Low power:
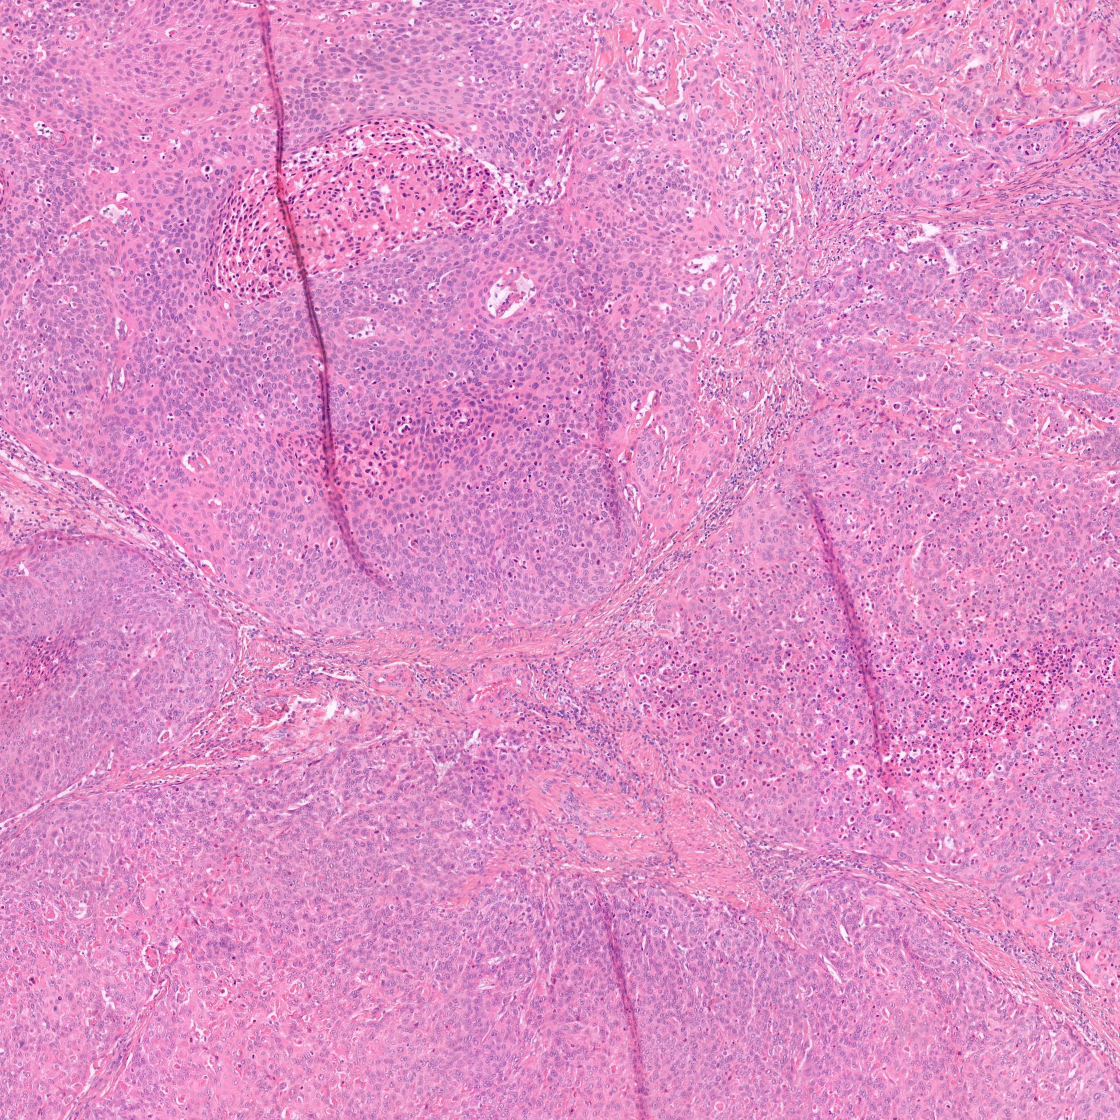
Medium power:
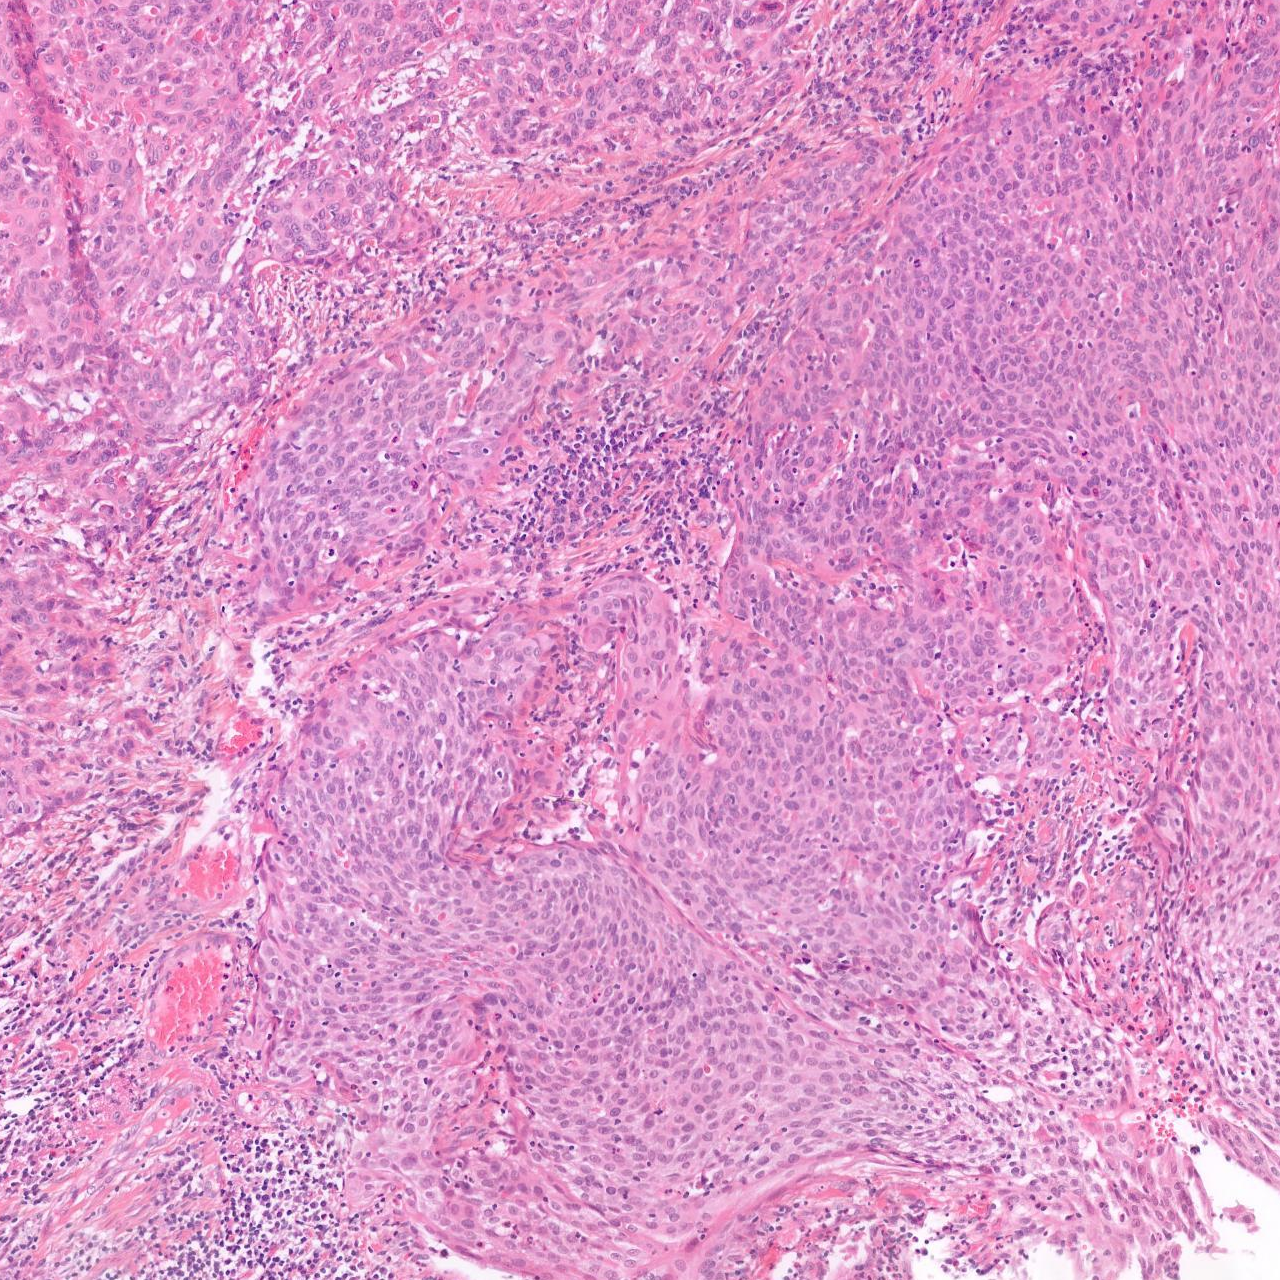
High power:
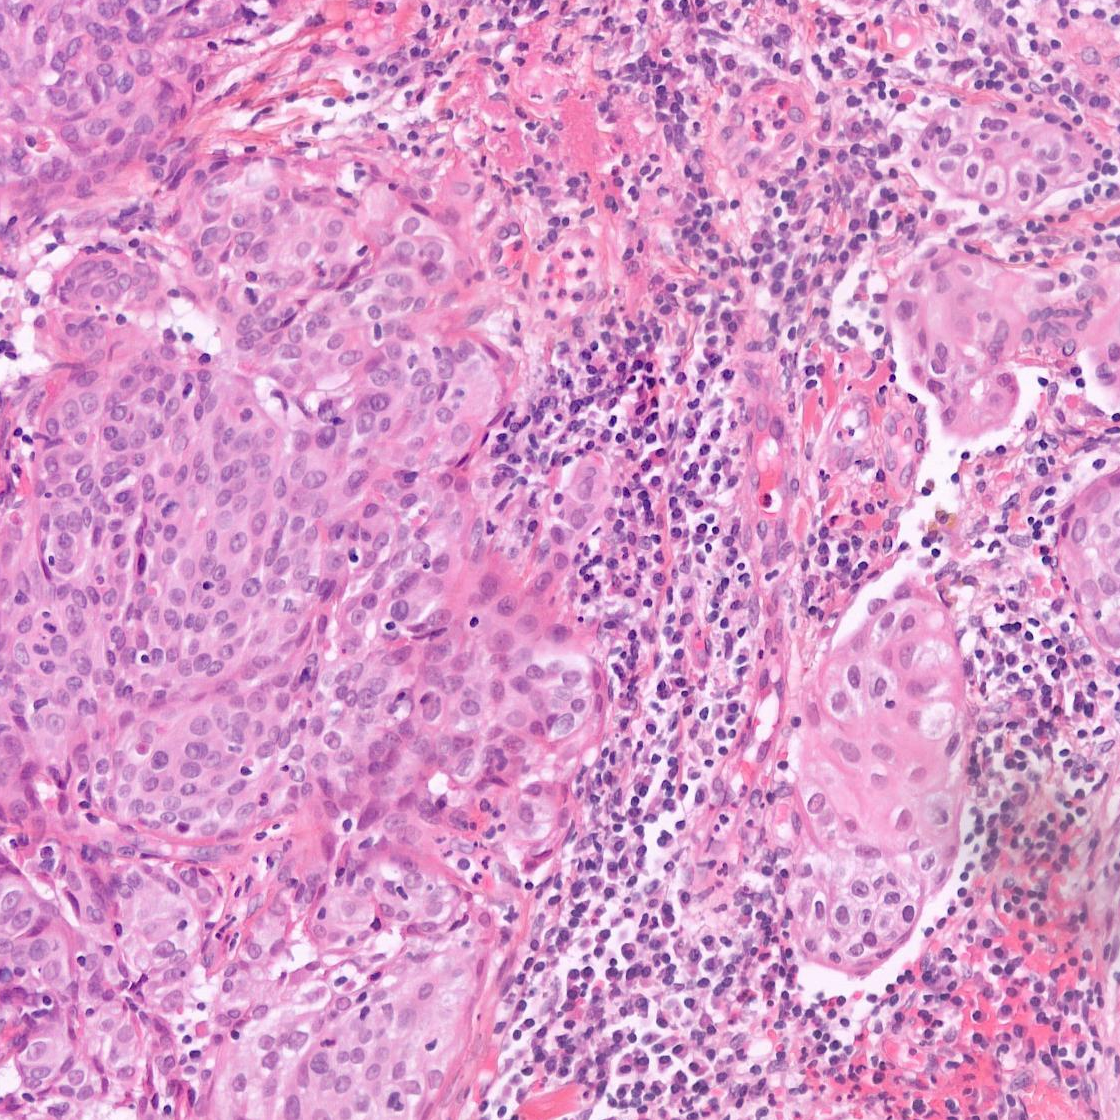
Biopsy of the uterine cervix.
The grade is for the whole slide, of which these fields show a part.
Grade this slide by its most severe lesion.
Invasive cancer (squamous carcinoma).